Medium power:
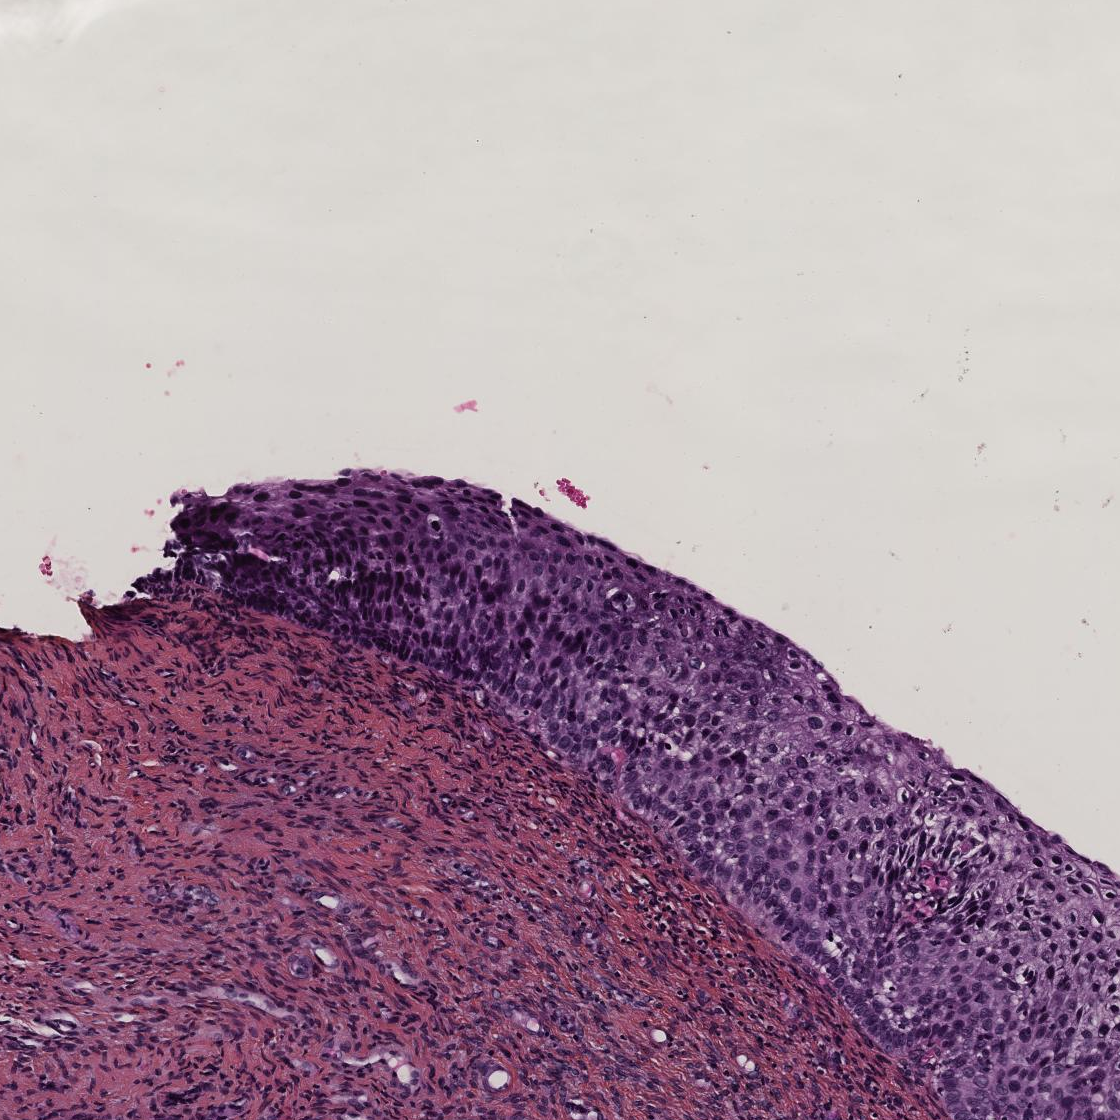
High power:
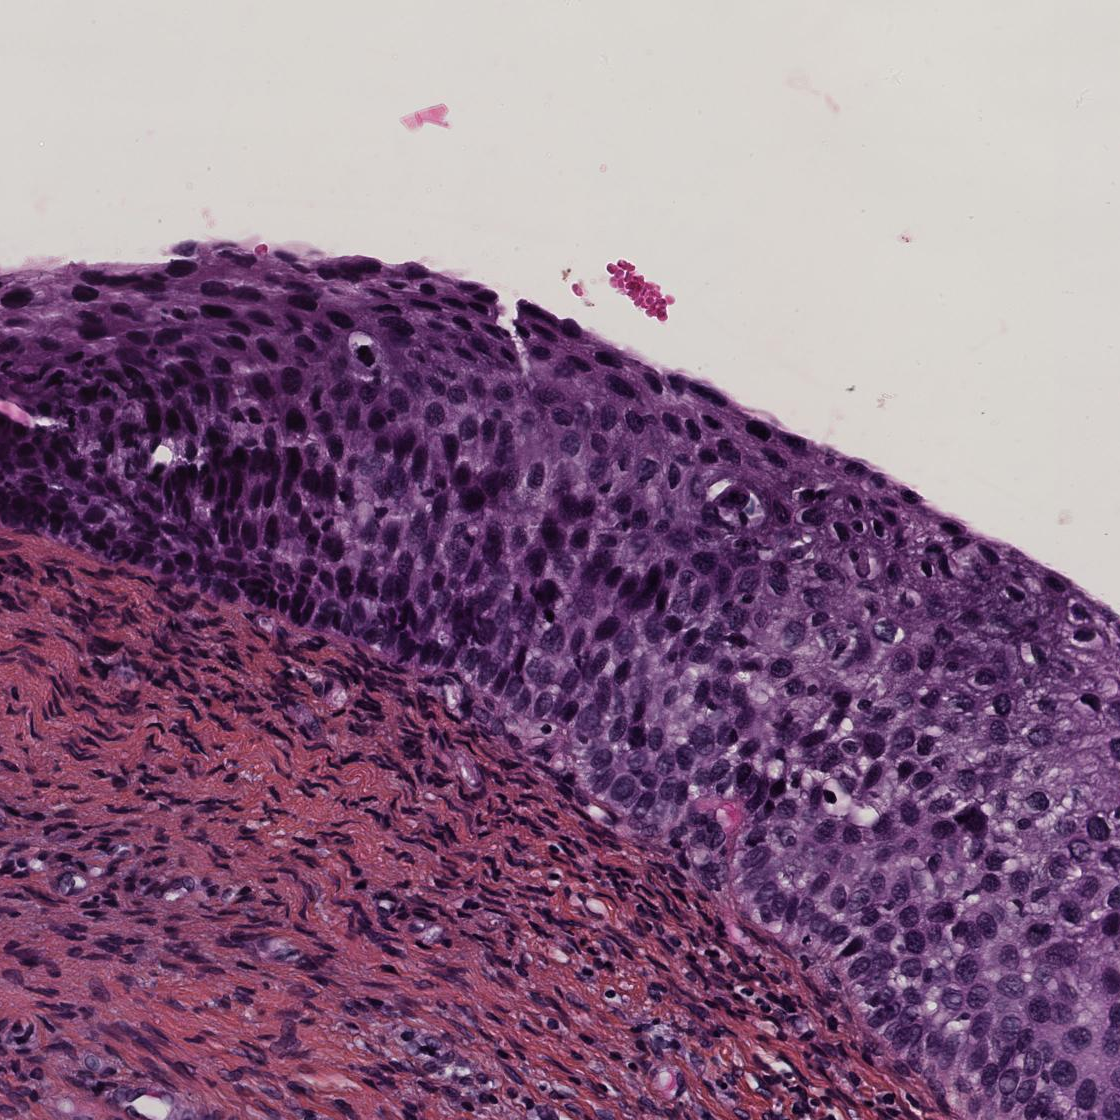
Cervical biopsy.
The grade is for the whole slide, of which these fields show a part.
HSIL (high-grade squamous intraepithelial lesion).